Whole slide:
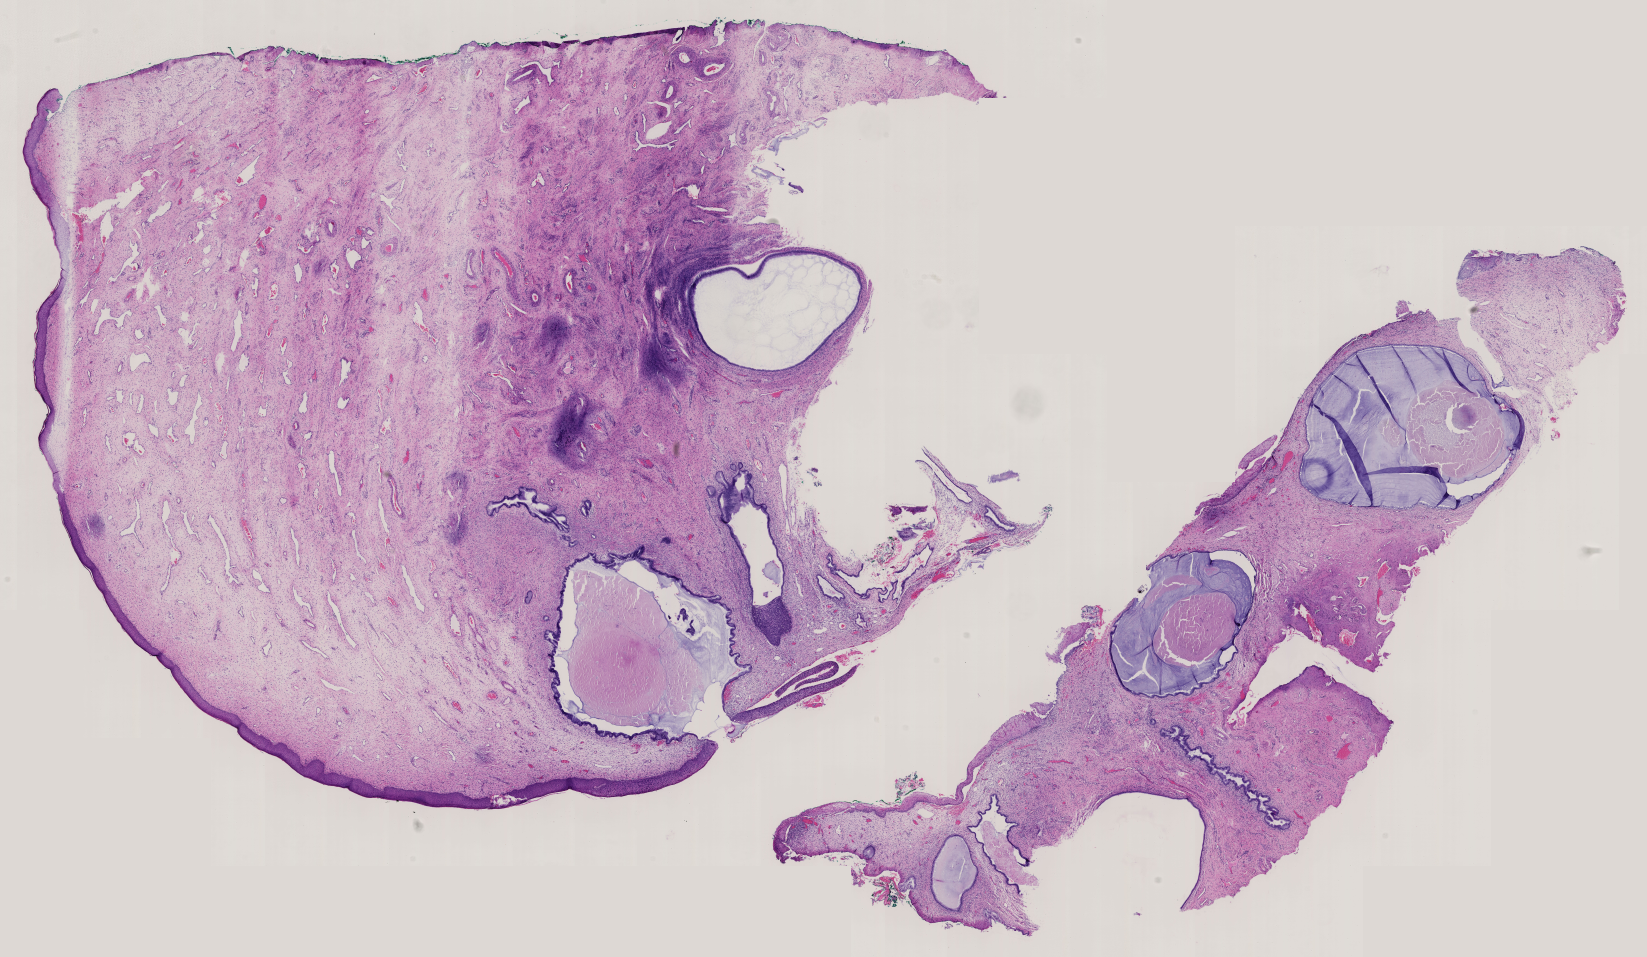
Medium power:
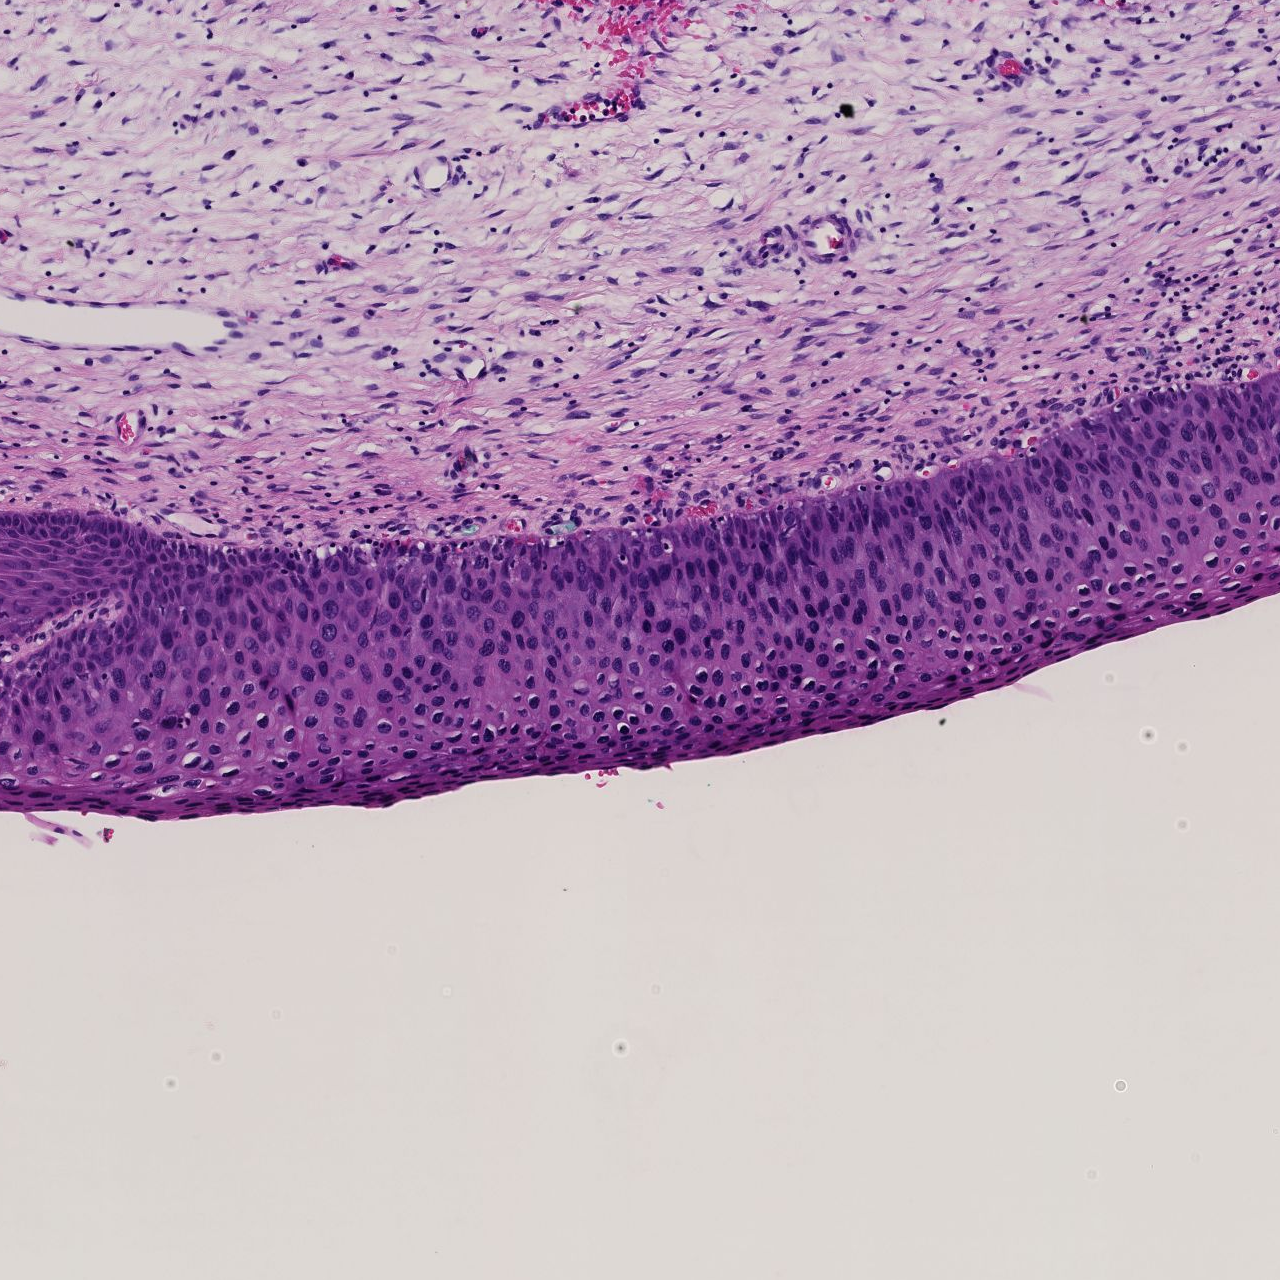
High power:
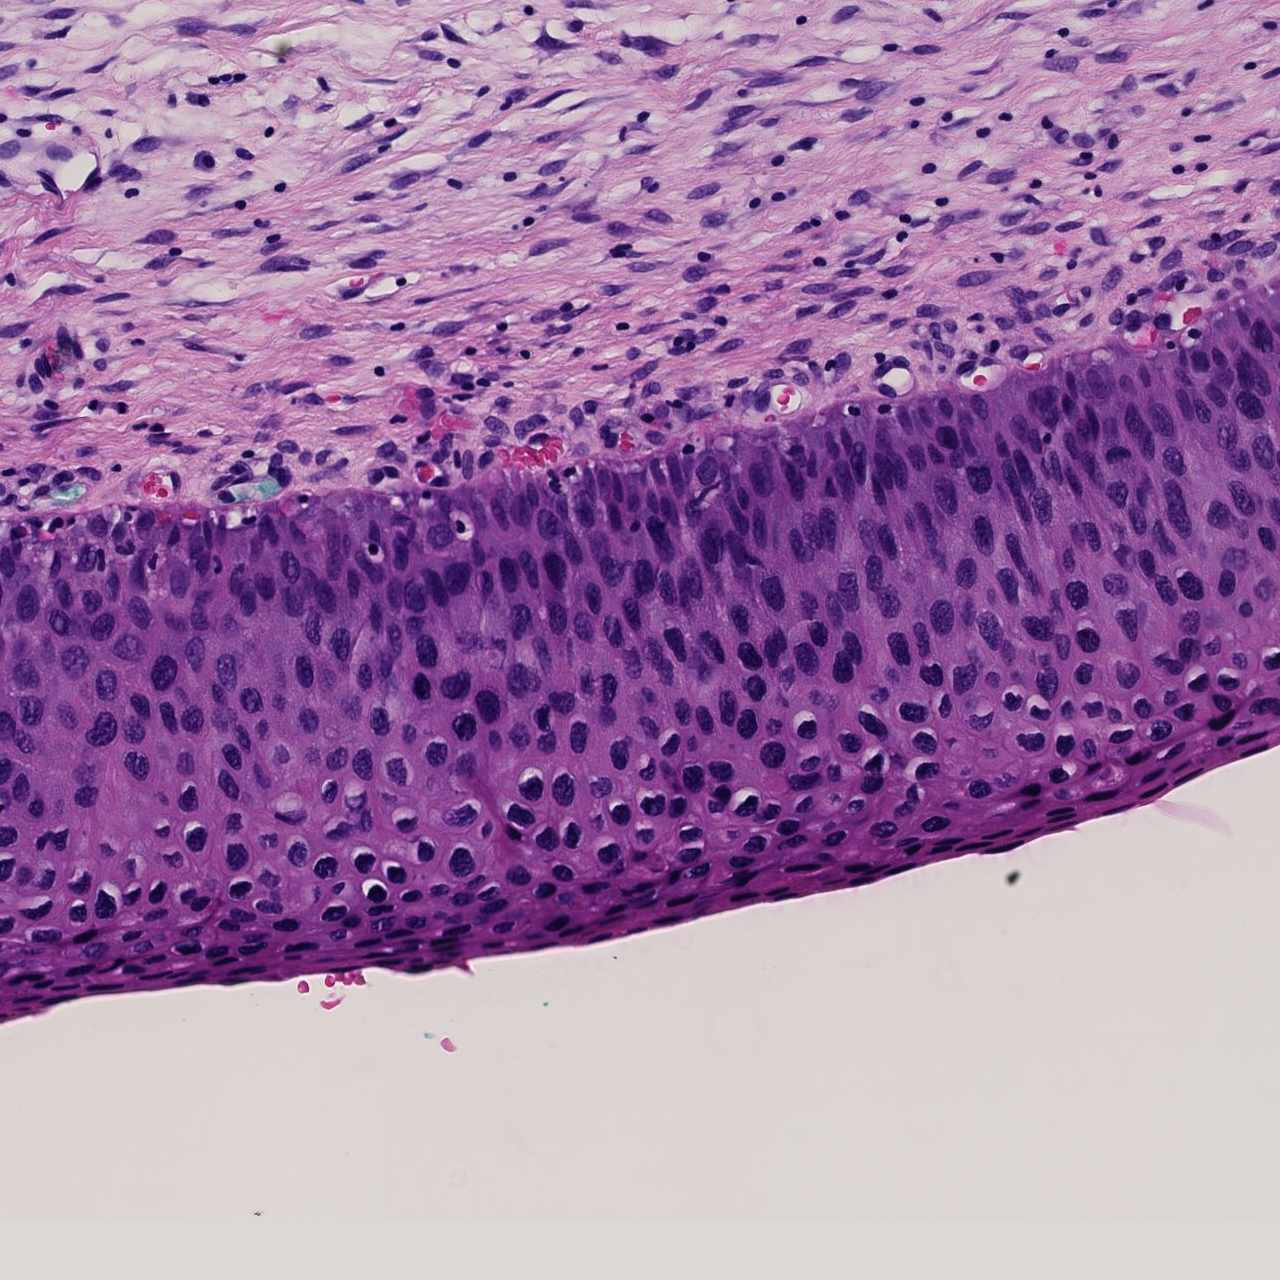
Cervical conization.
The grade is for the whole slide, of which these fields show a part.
Slide grade: high-grade squamous intraepithelial lesion.